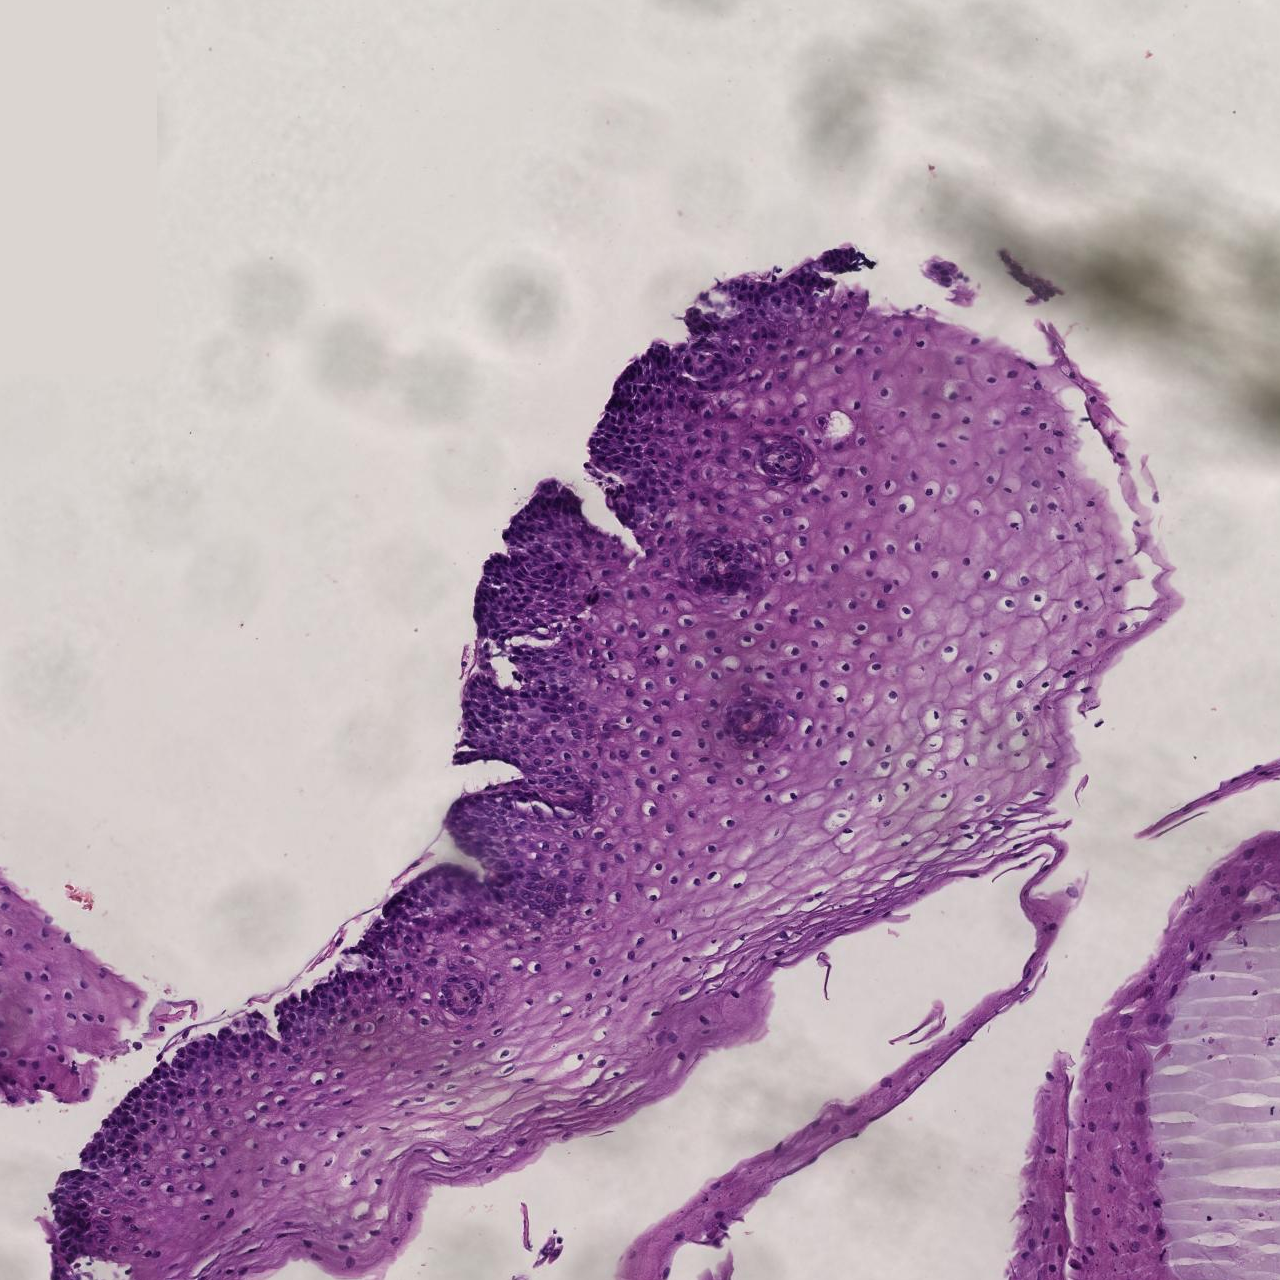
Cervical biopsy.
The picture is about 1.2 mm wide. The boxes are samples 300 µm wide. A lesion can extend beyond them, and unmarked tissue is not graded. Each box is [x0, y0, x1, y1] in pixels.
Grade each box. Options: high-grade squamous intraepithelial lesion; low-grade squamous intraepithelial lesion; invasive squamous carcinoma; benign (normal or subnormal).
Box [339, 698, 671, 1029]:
Benign (normal or subnormal).
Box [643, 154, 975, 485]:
Benign (normal or subnormal).